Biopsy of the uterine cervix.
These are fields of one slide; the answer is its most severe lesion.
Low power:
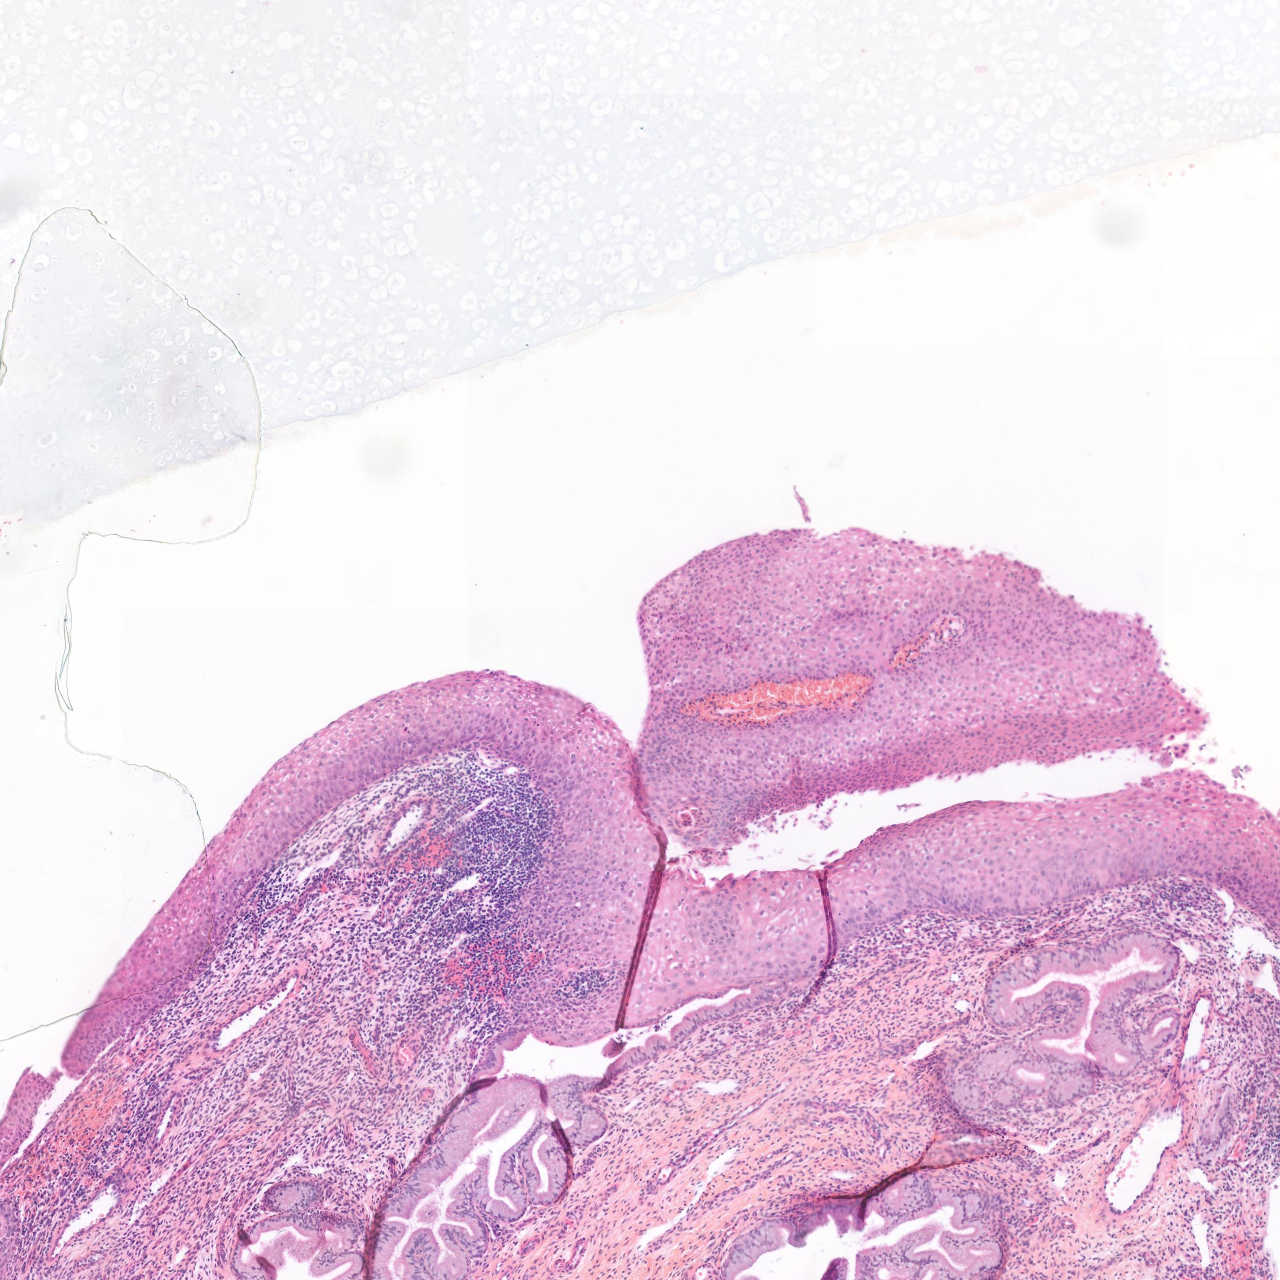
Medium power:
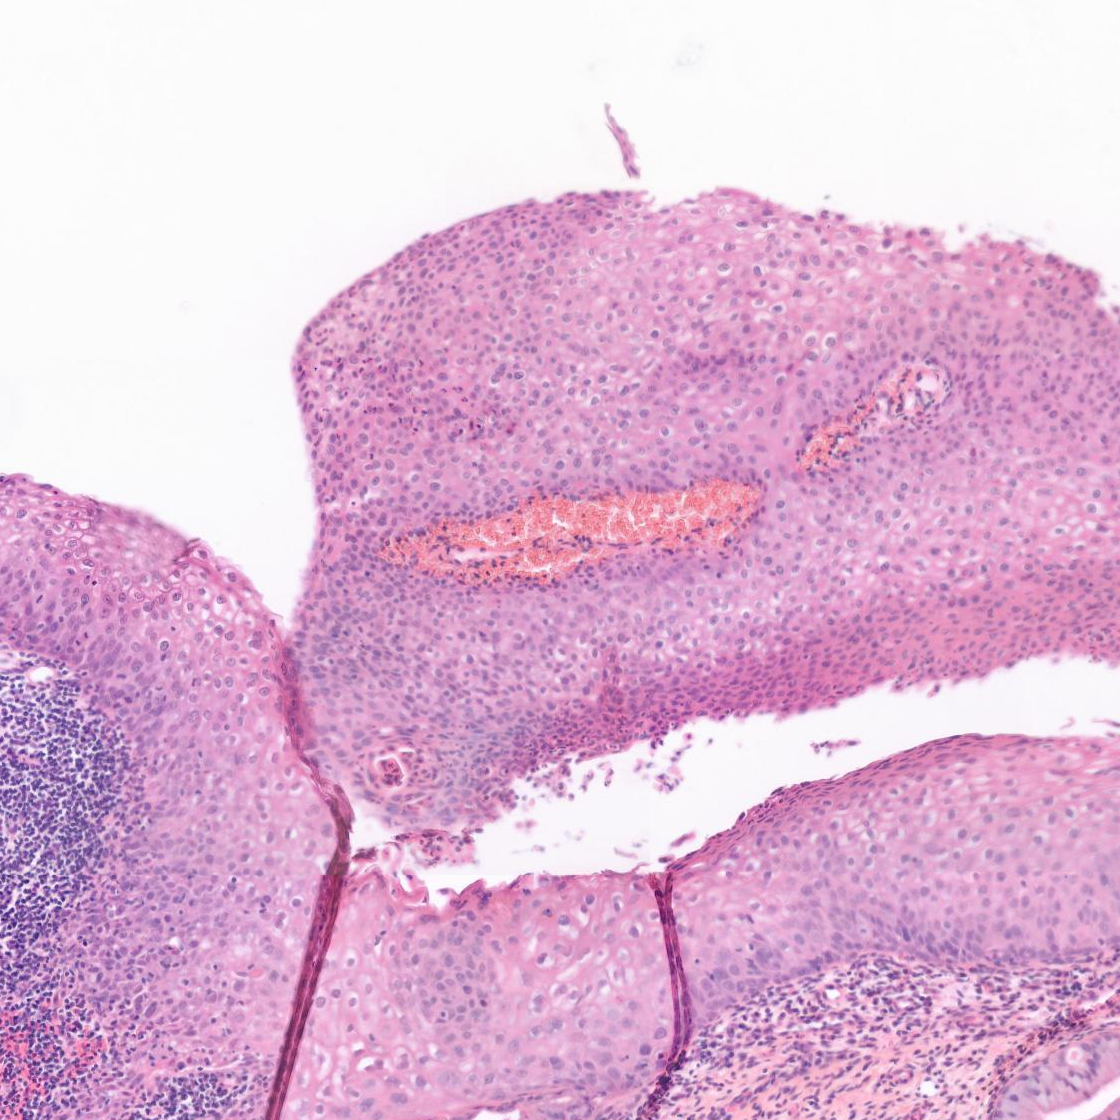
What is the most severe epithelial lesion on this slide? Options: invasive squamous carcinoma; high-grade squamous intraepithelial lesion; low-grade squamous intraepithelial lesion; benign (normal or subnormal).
High-grade squamous intraepithelial lesion.